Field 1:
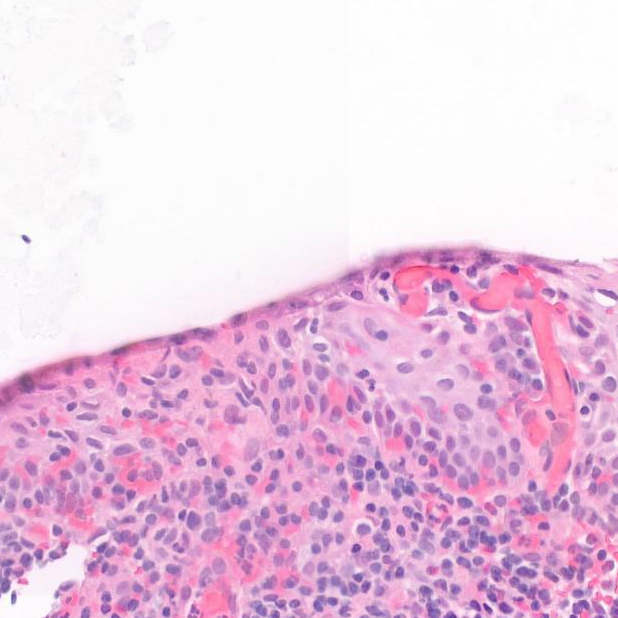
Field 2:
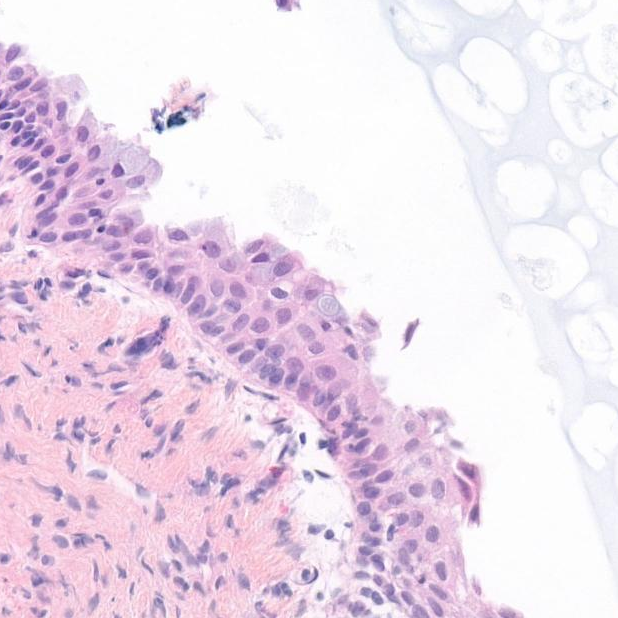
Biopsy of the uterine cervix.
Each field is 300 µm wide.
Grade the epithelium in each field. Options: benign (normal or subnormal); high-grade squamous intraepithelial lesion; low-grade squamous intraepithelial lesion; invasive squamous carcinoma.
Field 1: low-grade squamous intraepithelial lesion.
Field 2: benign (normal or subnormal).